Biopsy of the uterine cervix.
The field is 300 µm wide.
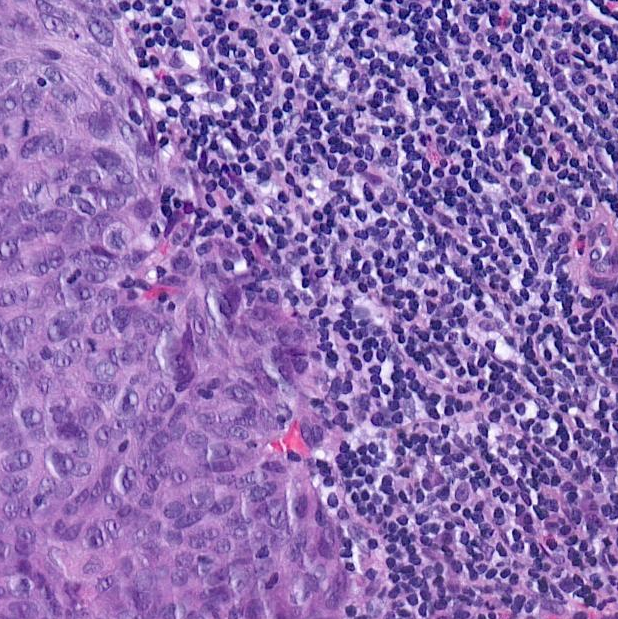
Invasive cancer (squamous carcinoma).